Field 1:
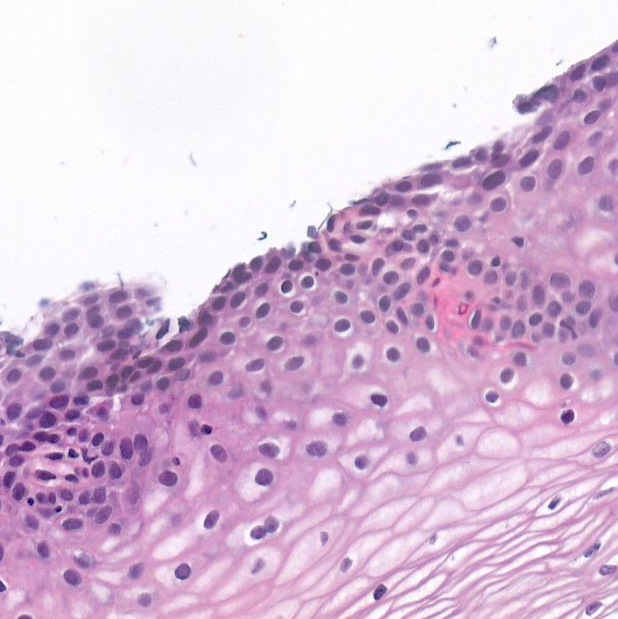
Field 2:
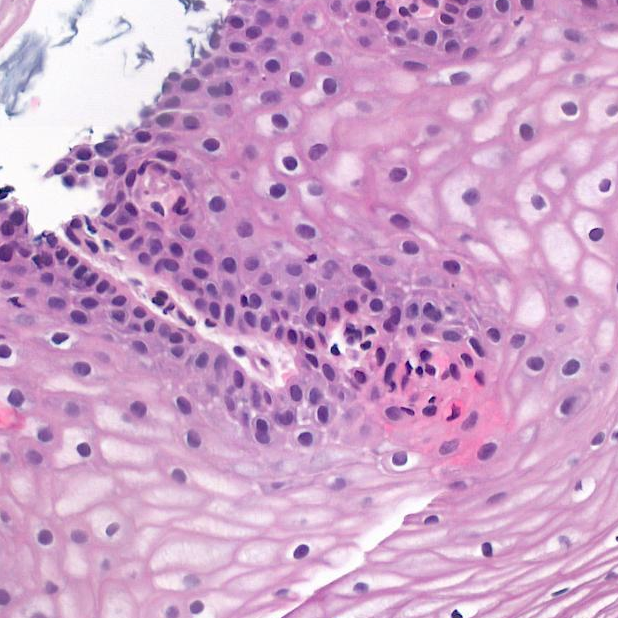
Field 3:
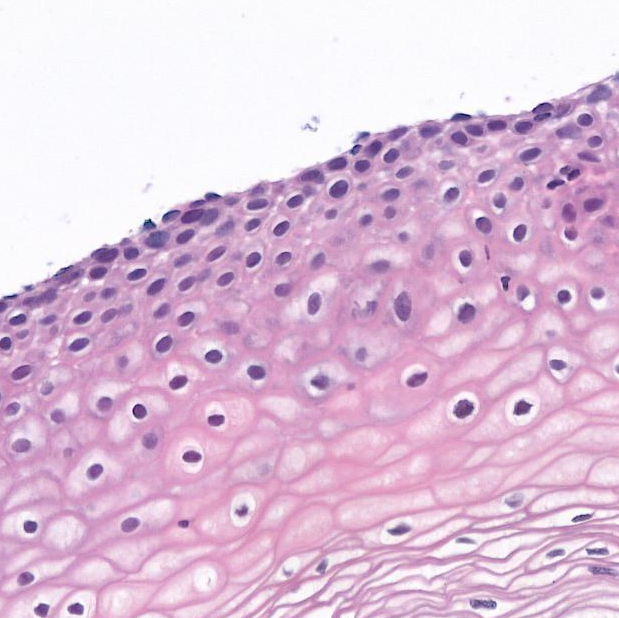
Biopsy of the uterine cervix.
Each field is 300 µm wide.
Field 1: benign.
Field 2: benign.
Field 3: benign.